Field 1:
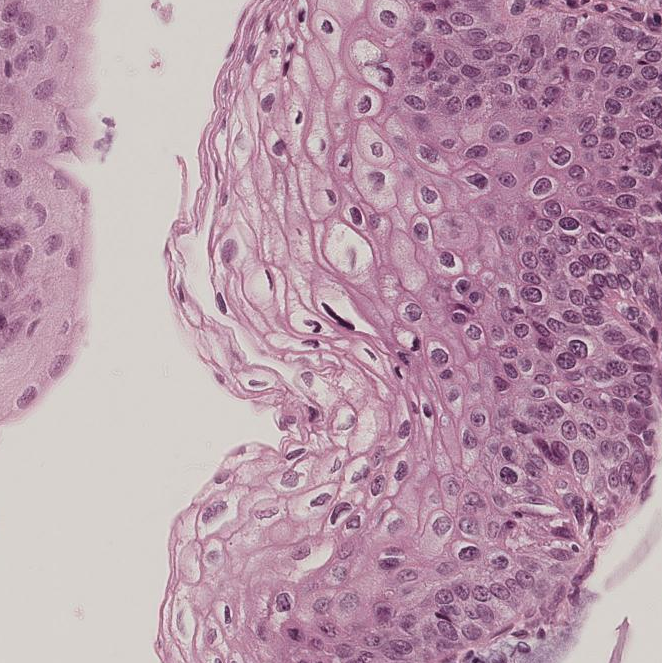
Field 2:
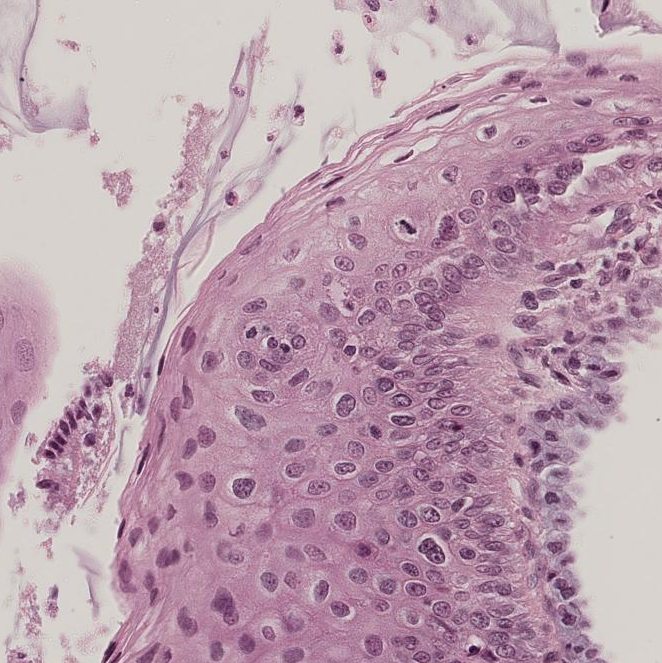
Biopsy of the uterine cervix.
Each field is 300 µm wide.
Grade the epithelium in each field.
Field 1: LSIL (low-grade squamous intraepithelial lesion).
Field 2: LSIL (low-grade squamous intraepithelial lesion).